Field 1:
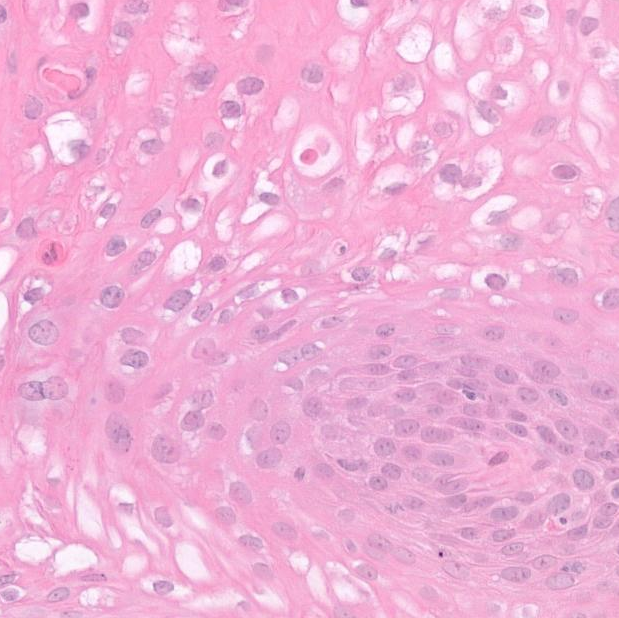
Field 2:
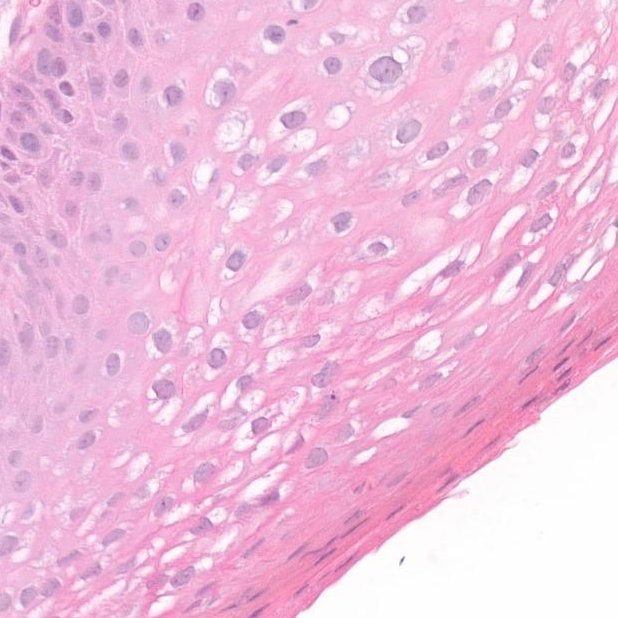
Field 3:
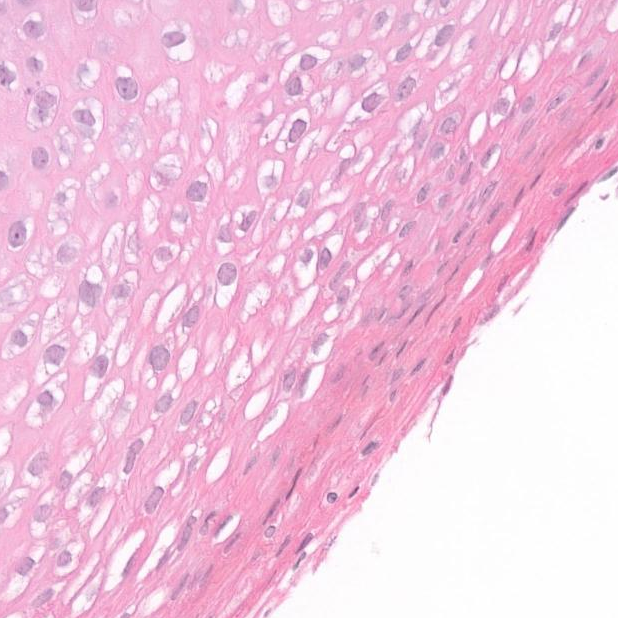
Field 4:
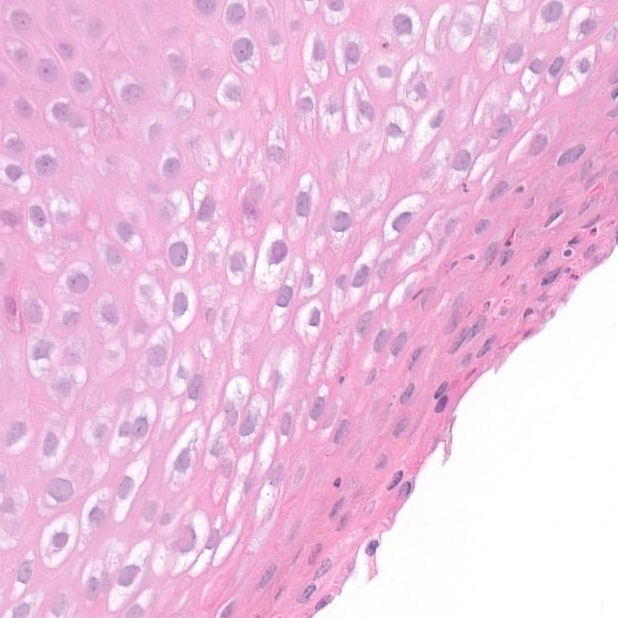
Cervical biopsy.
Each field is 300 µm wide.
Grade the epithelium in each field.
Field 1: LSIL (low-grade squamous intraepithelial lesion).
Field 2: LSIL (low-grade squamous intraepithelial lesion).
Field 3: LSIL (low-grade squamous intraepithelial lesion).
Field 4: LSIL (low-grade squamous intraepithelial lesion).